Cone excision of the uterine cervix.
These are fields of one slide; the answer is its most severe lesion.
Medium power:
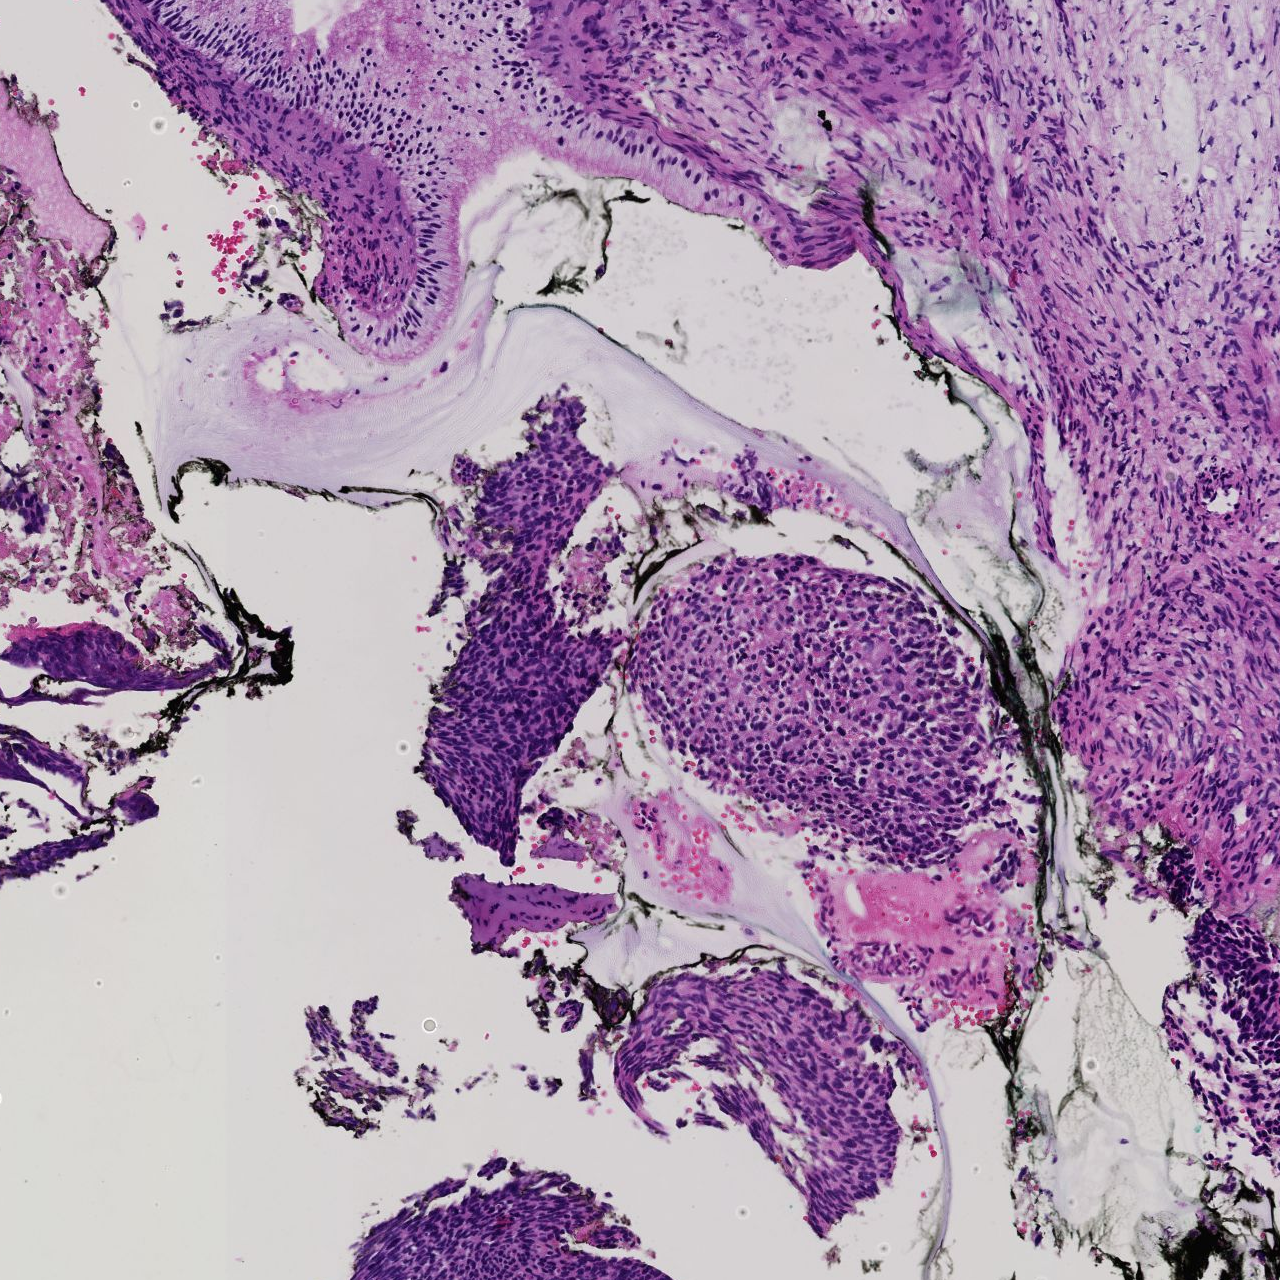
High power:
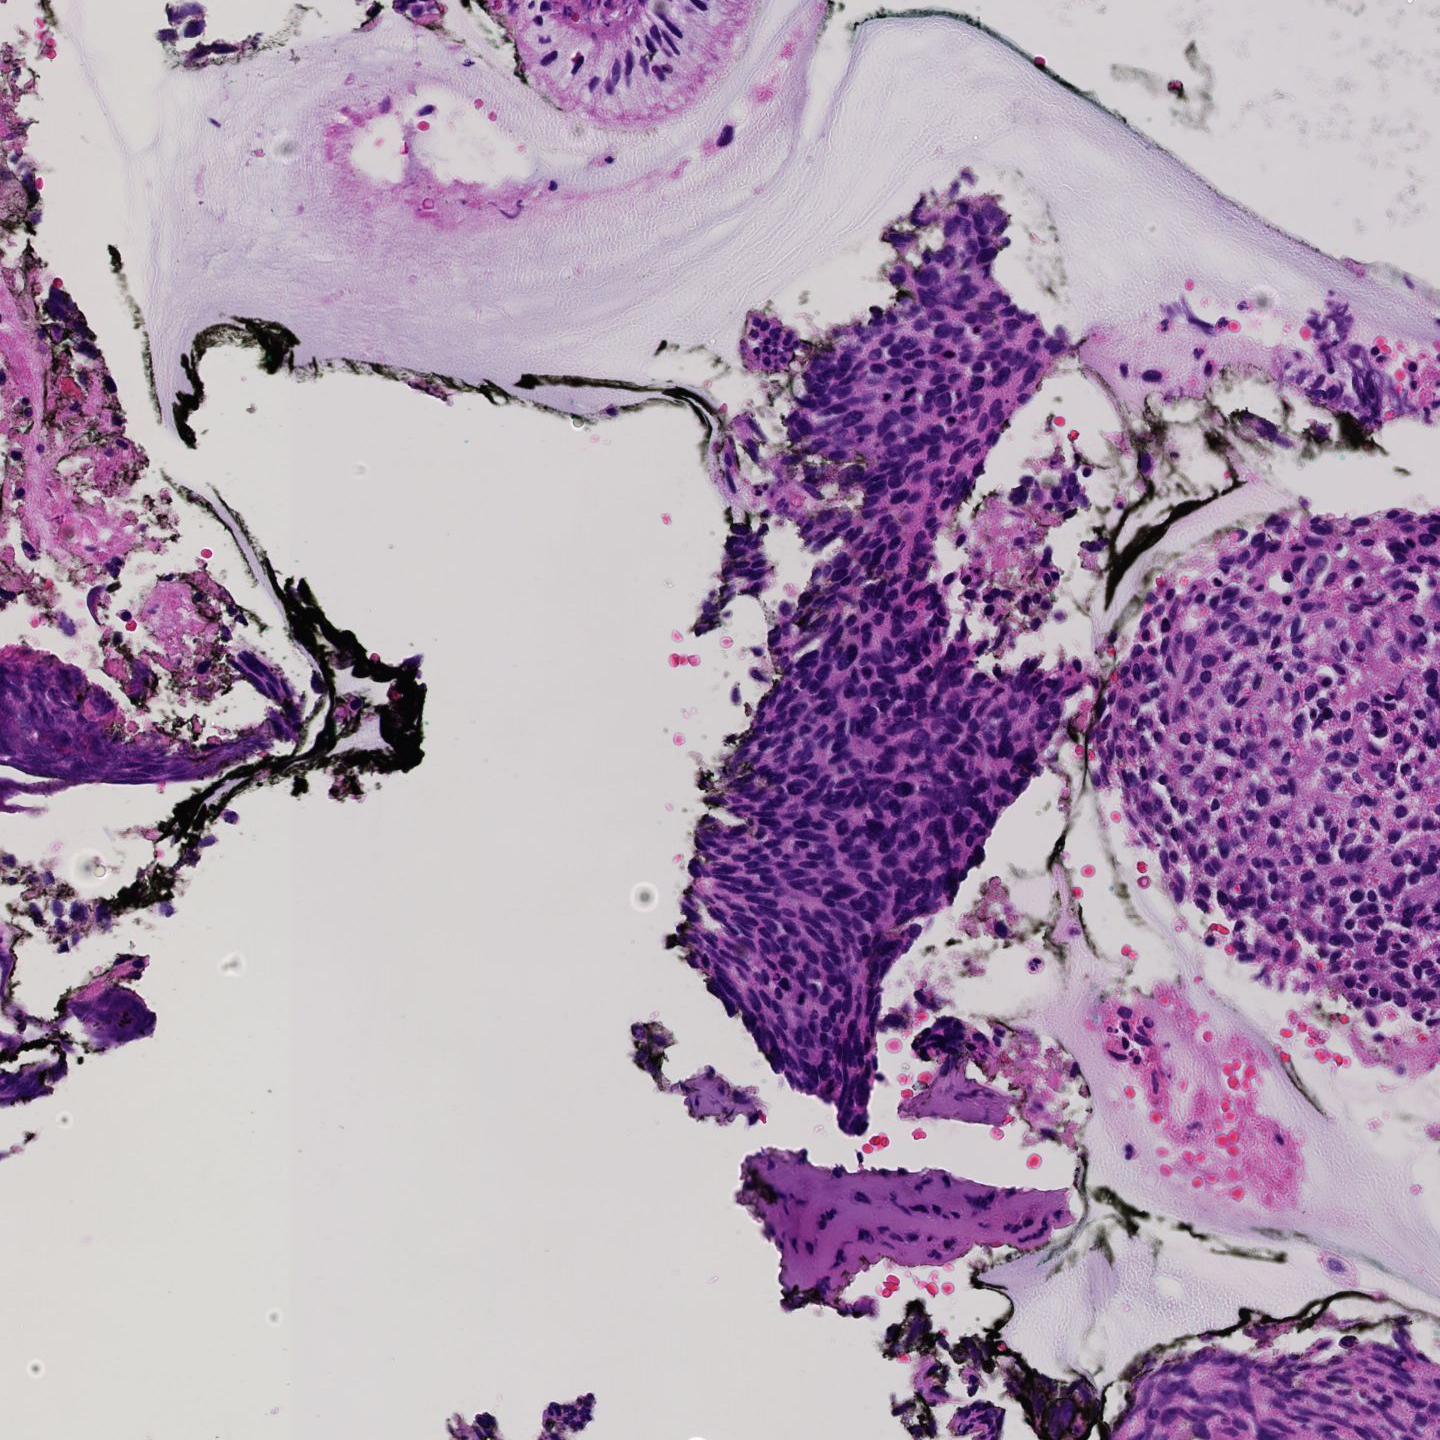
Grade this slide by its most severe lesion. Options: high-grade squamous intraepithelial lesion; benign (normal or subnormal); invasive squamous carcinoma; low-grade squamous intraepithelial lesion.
High-grade squamous intraepithelial lesion.